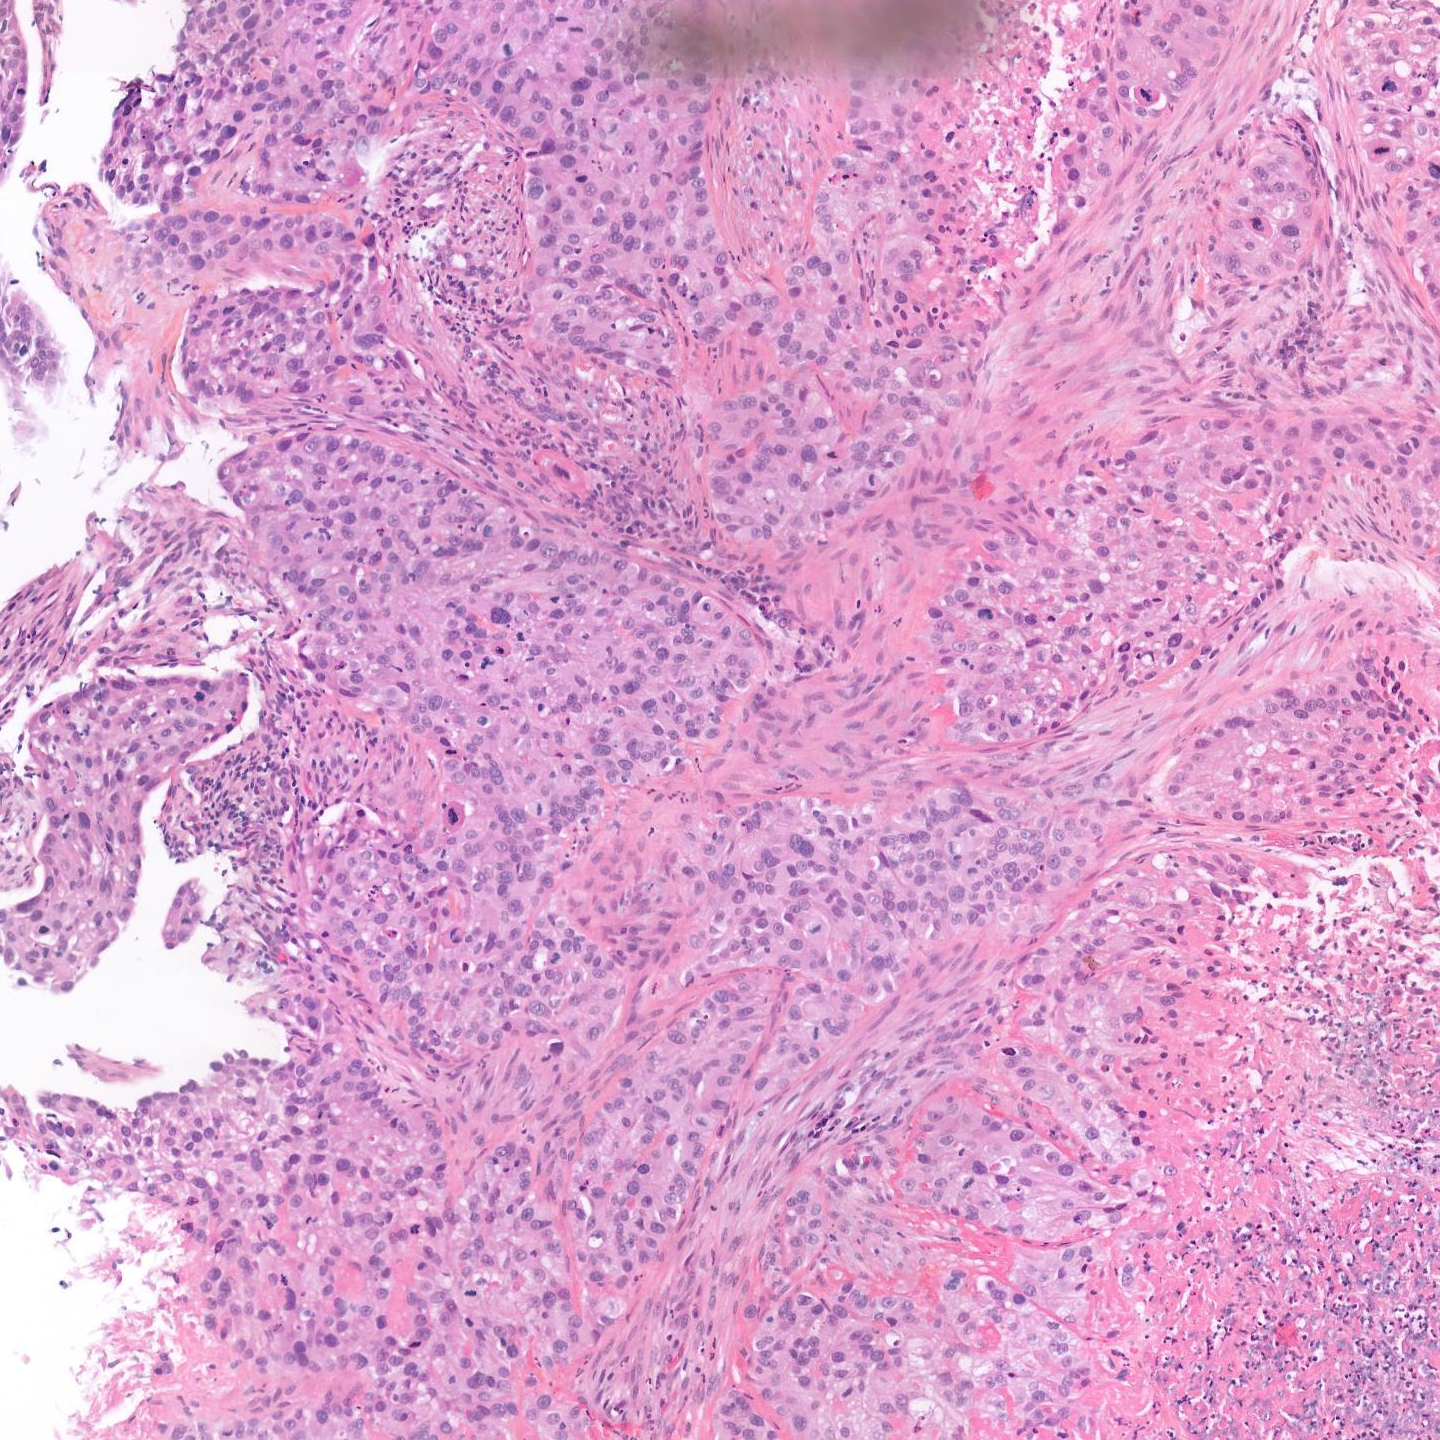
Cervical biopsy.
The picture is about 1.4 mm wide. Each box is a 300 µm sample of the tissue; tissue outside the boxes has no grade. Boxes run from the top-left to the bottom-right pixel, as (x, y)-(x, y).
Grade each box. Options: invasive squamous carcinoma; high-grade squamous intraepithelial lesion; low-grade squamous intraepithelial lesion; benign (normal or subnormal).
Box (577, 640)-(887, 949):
Invasive squamous carcinoma.